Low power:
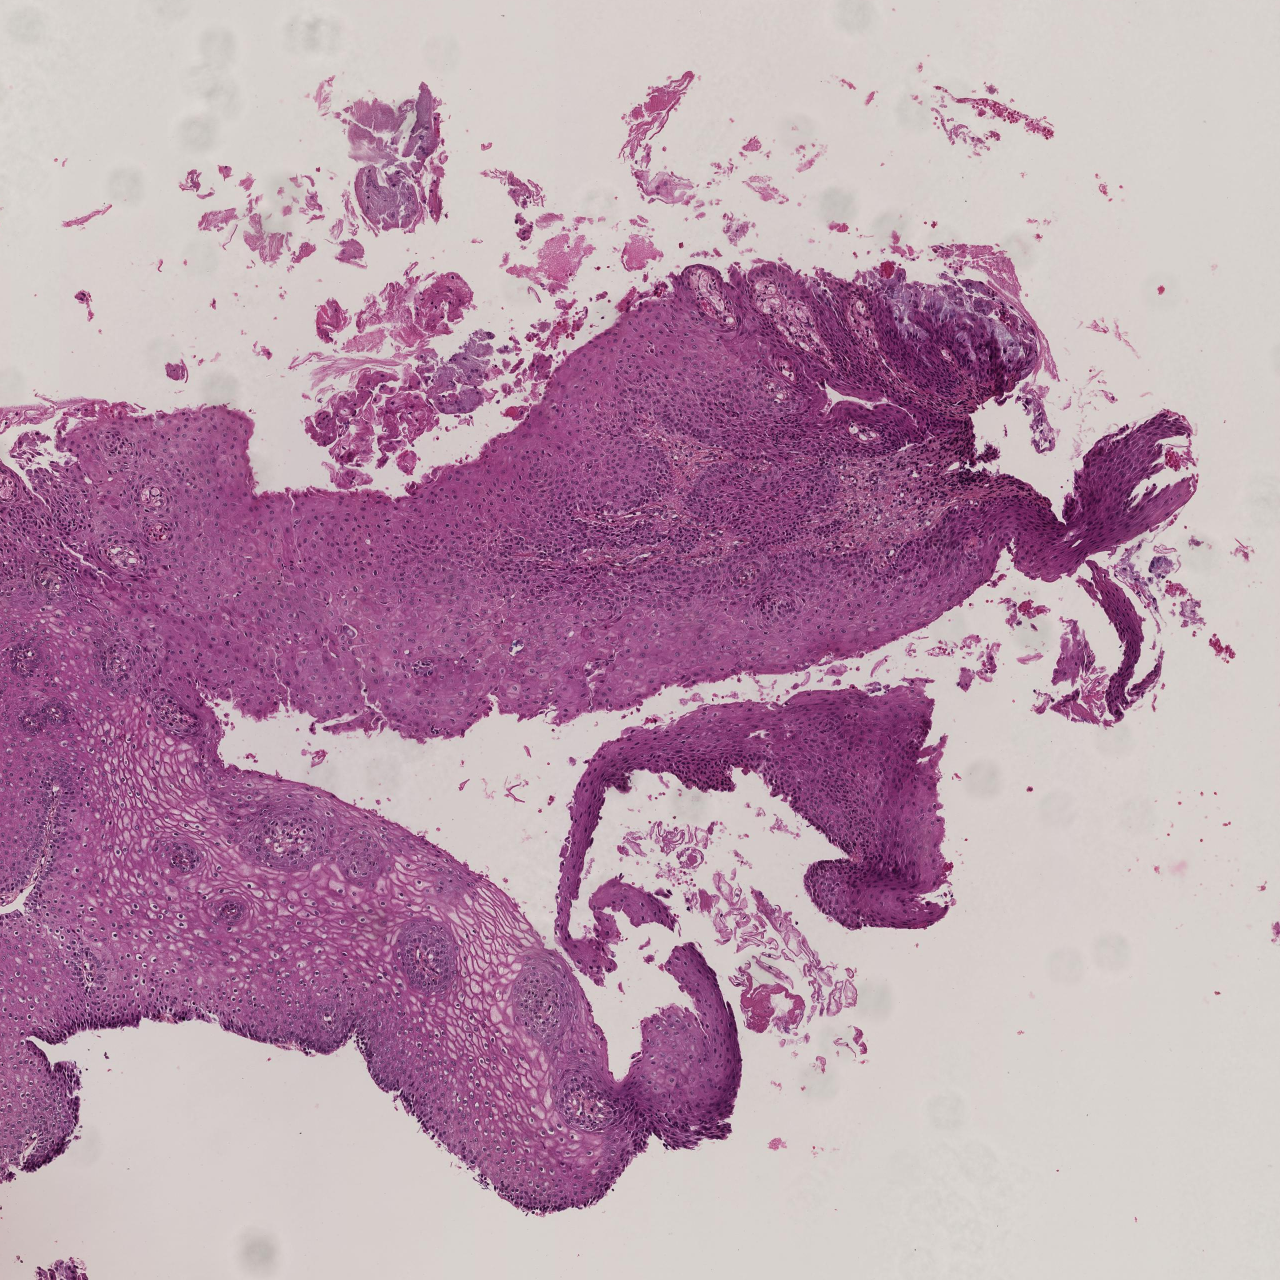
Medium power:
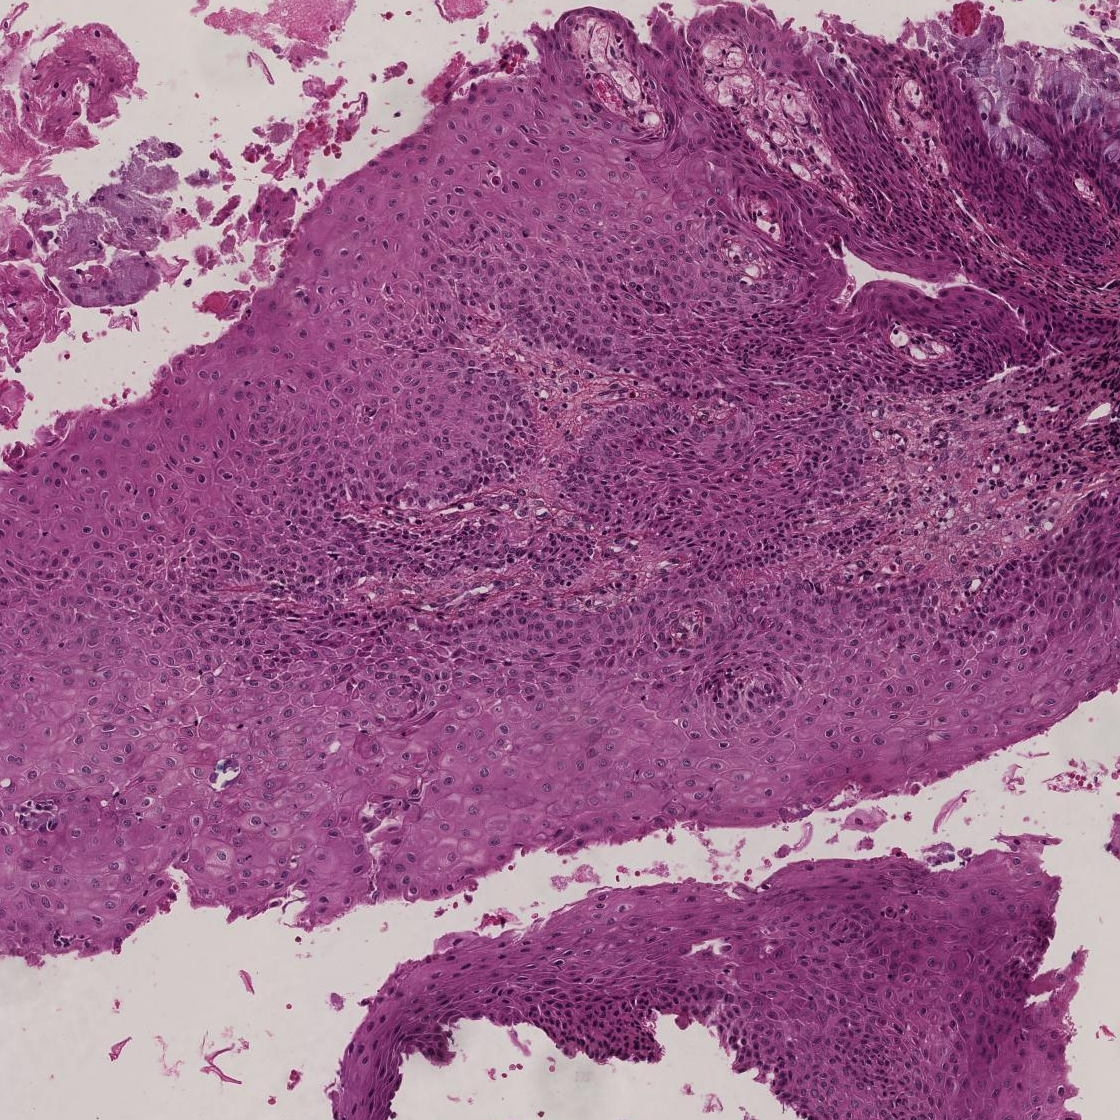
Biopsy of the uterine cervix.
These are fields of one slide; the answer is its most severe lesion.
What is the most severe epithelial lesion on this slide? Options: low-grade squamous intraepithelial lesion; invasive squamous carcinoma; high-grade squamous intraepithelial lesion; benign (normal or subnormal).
Benign (normal or subnormal).